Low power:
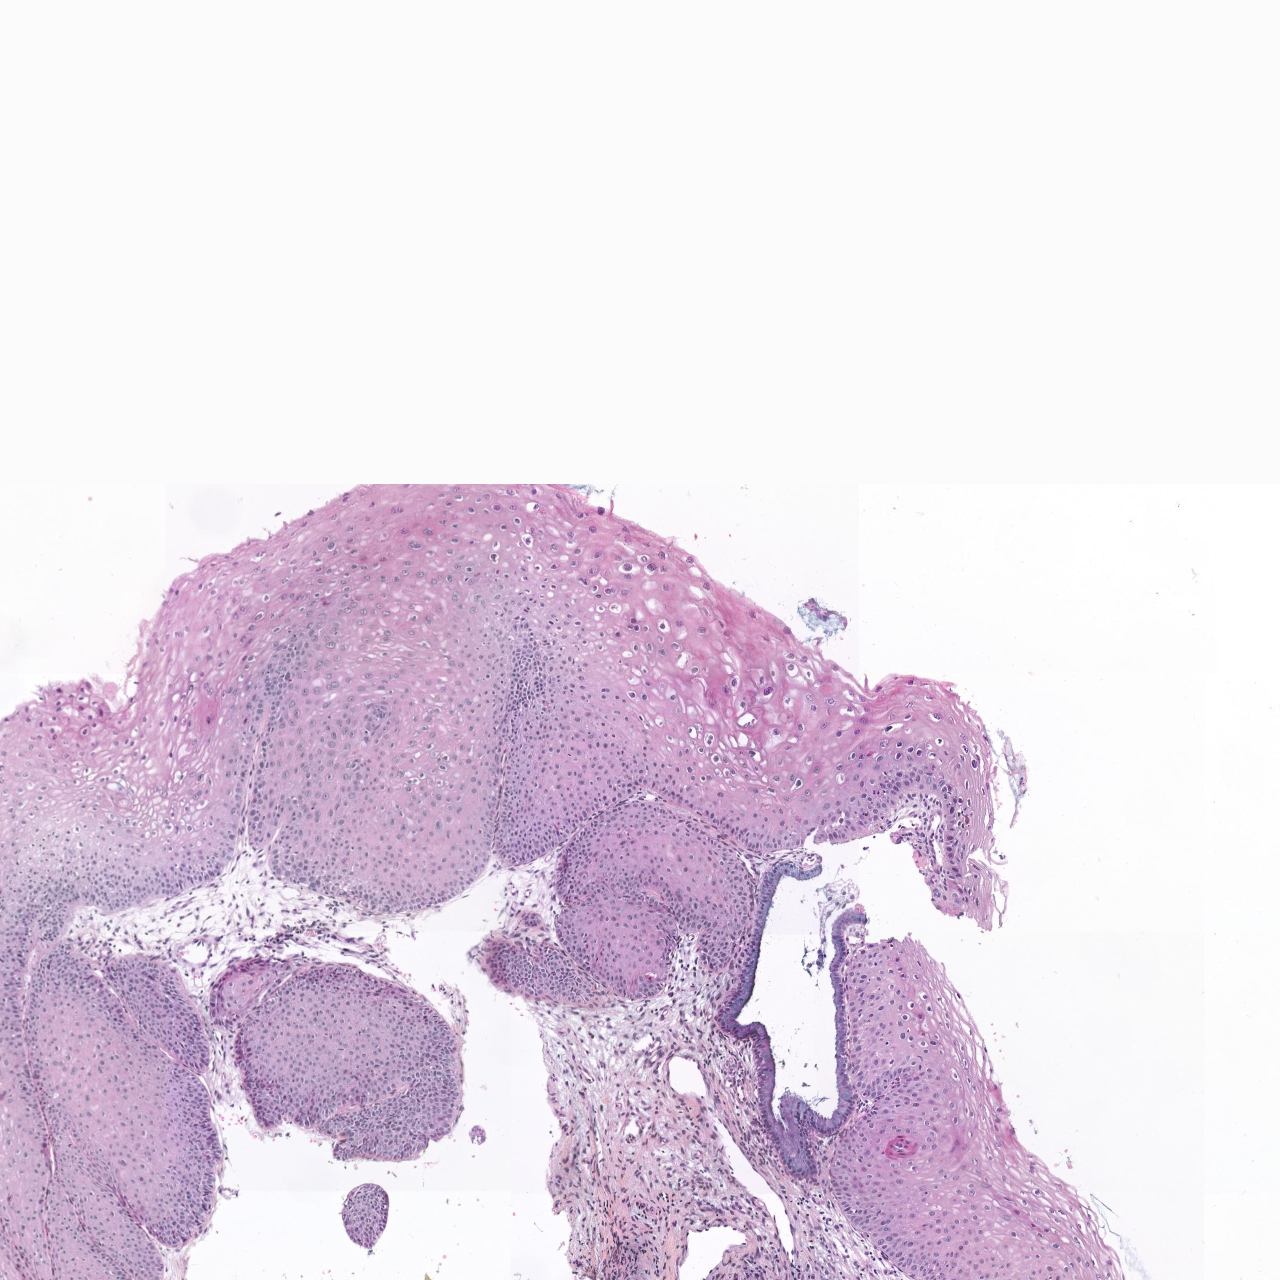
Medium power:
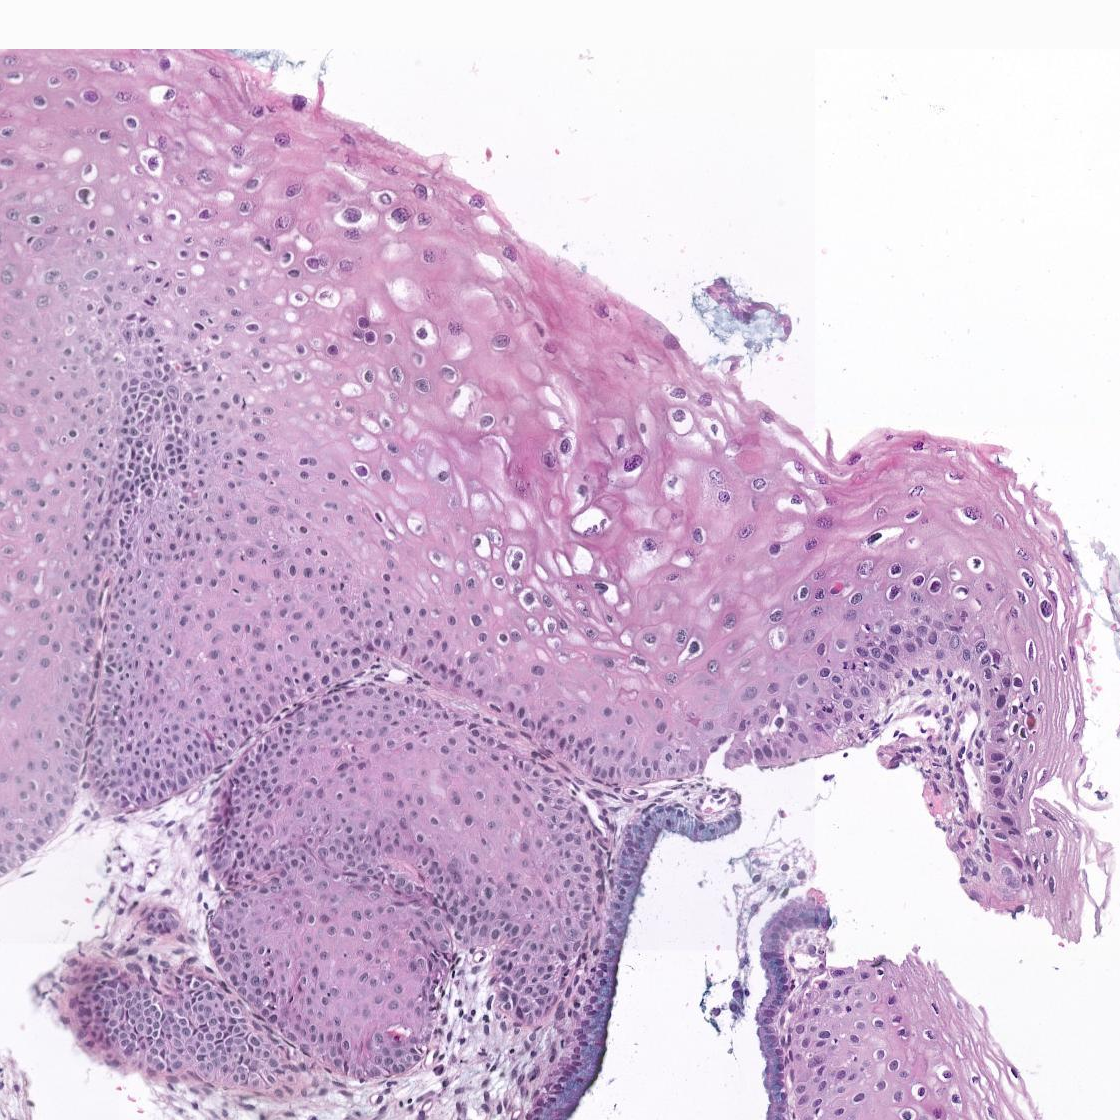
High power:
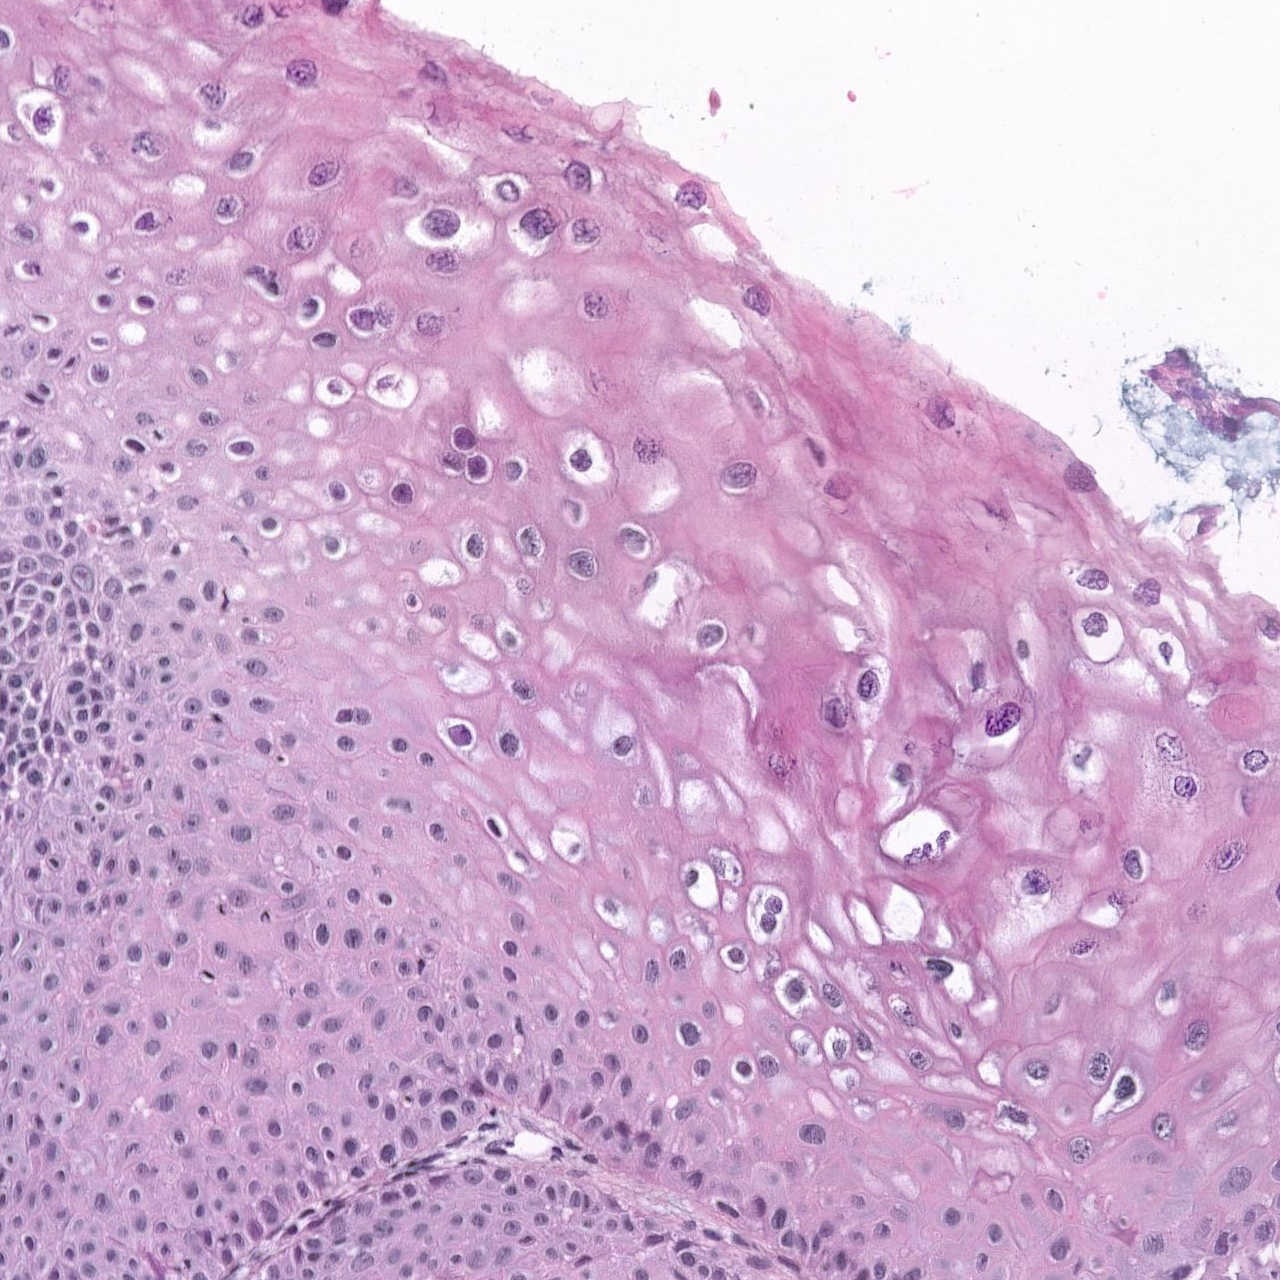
Biopsy of the uterine cervix.
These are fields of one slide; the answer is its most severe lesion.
LSIL (low-grade squamous intraepithelial lesion).